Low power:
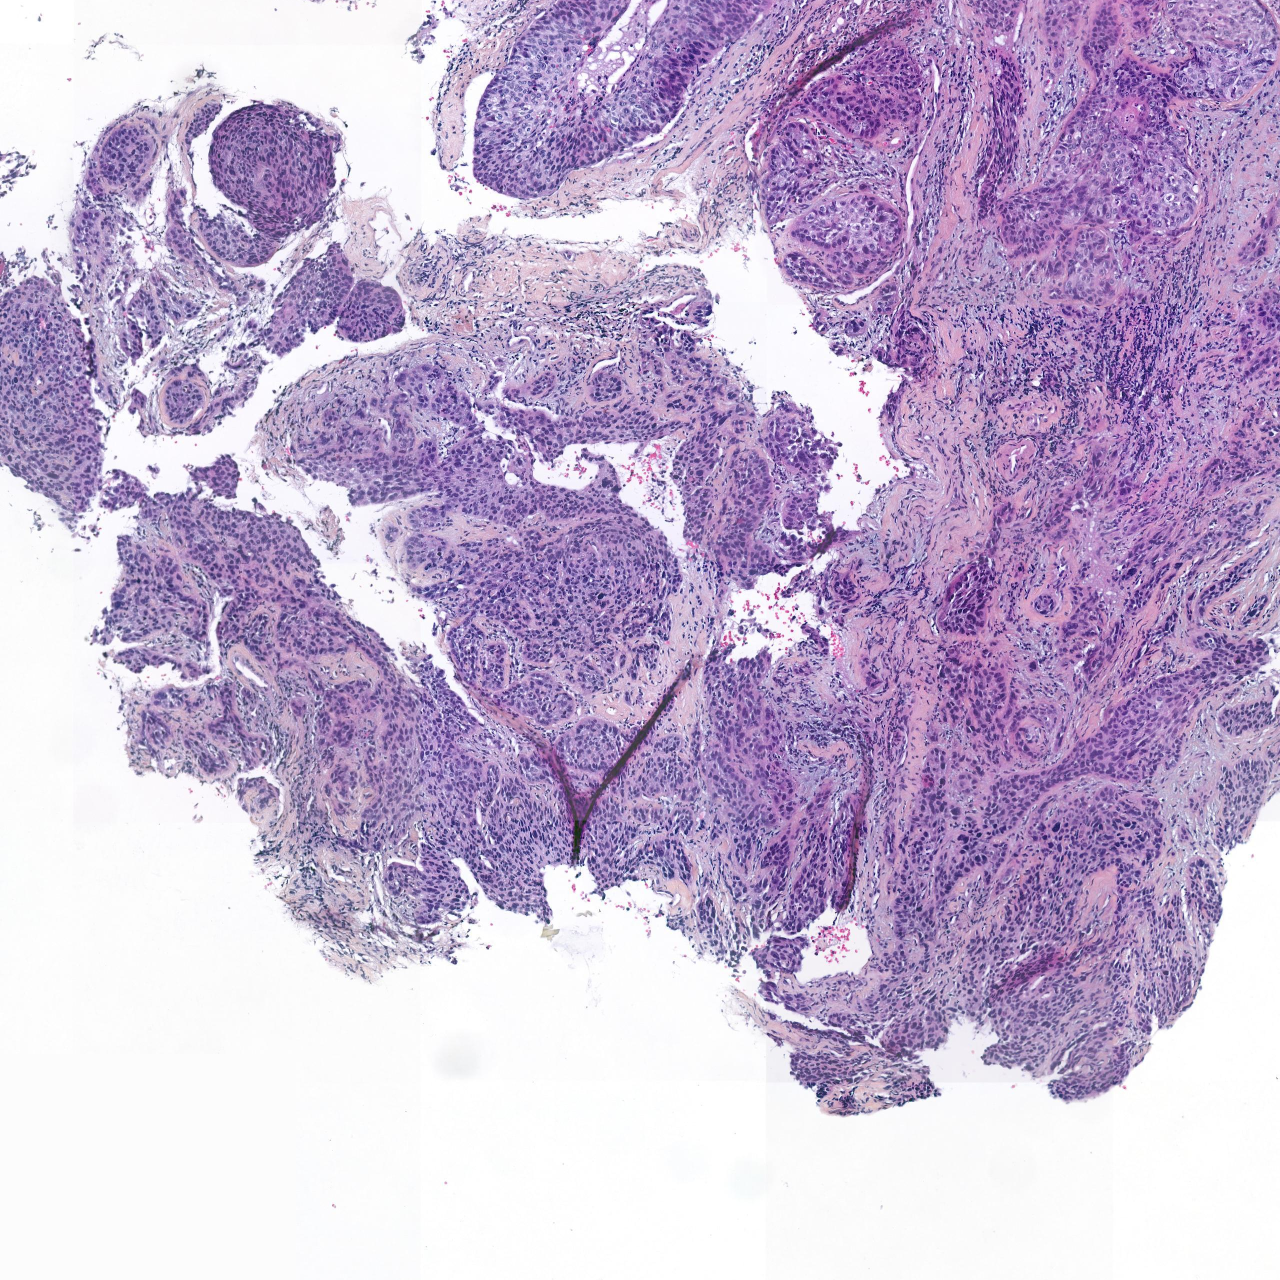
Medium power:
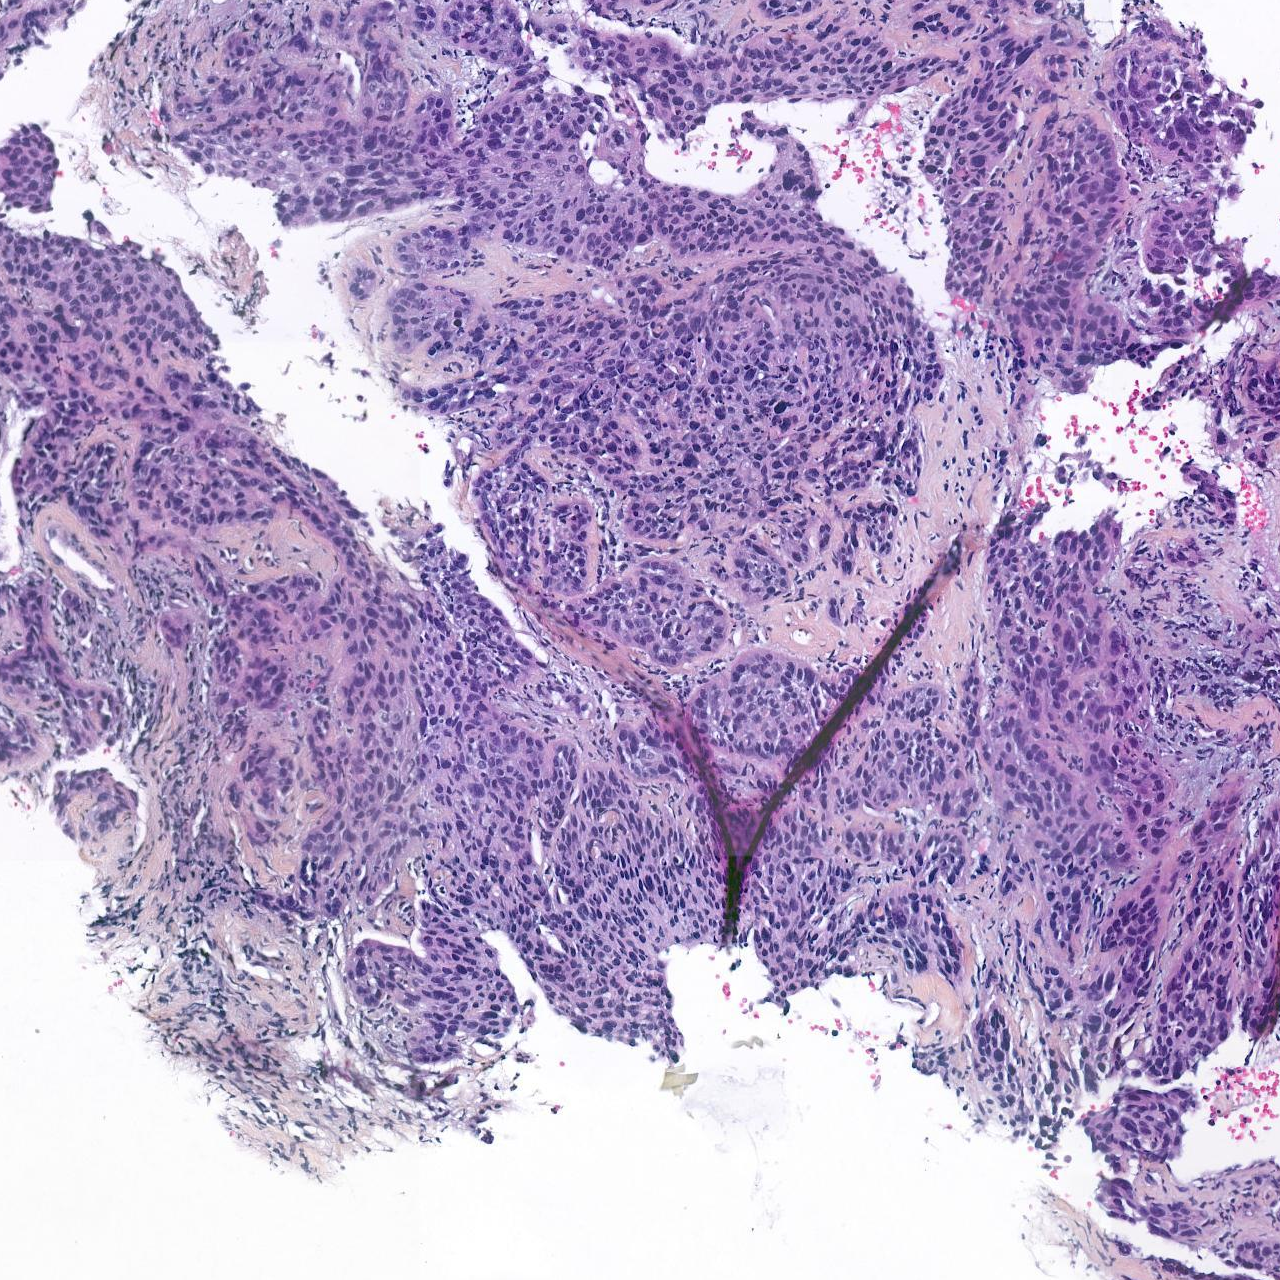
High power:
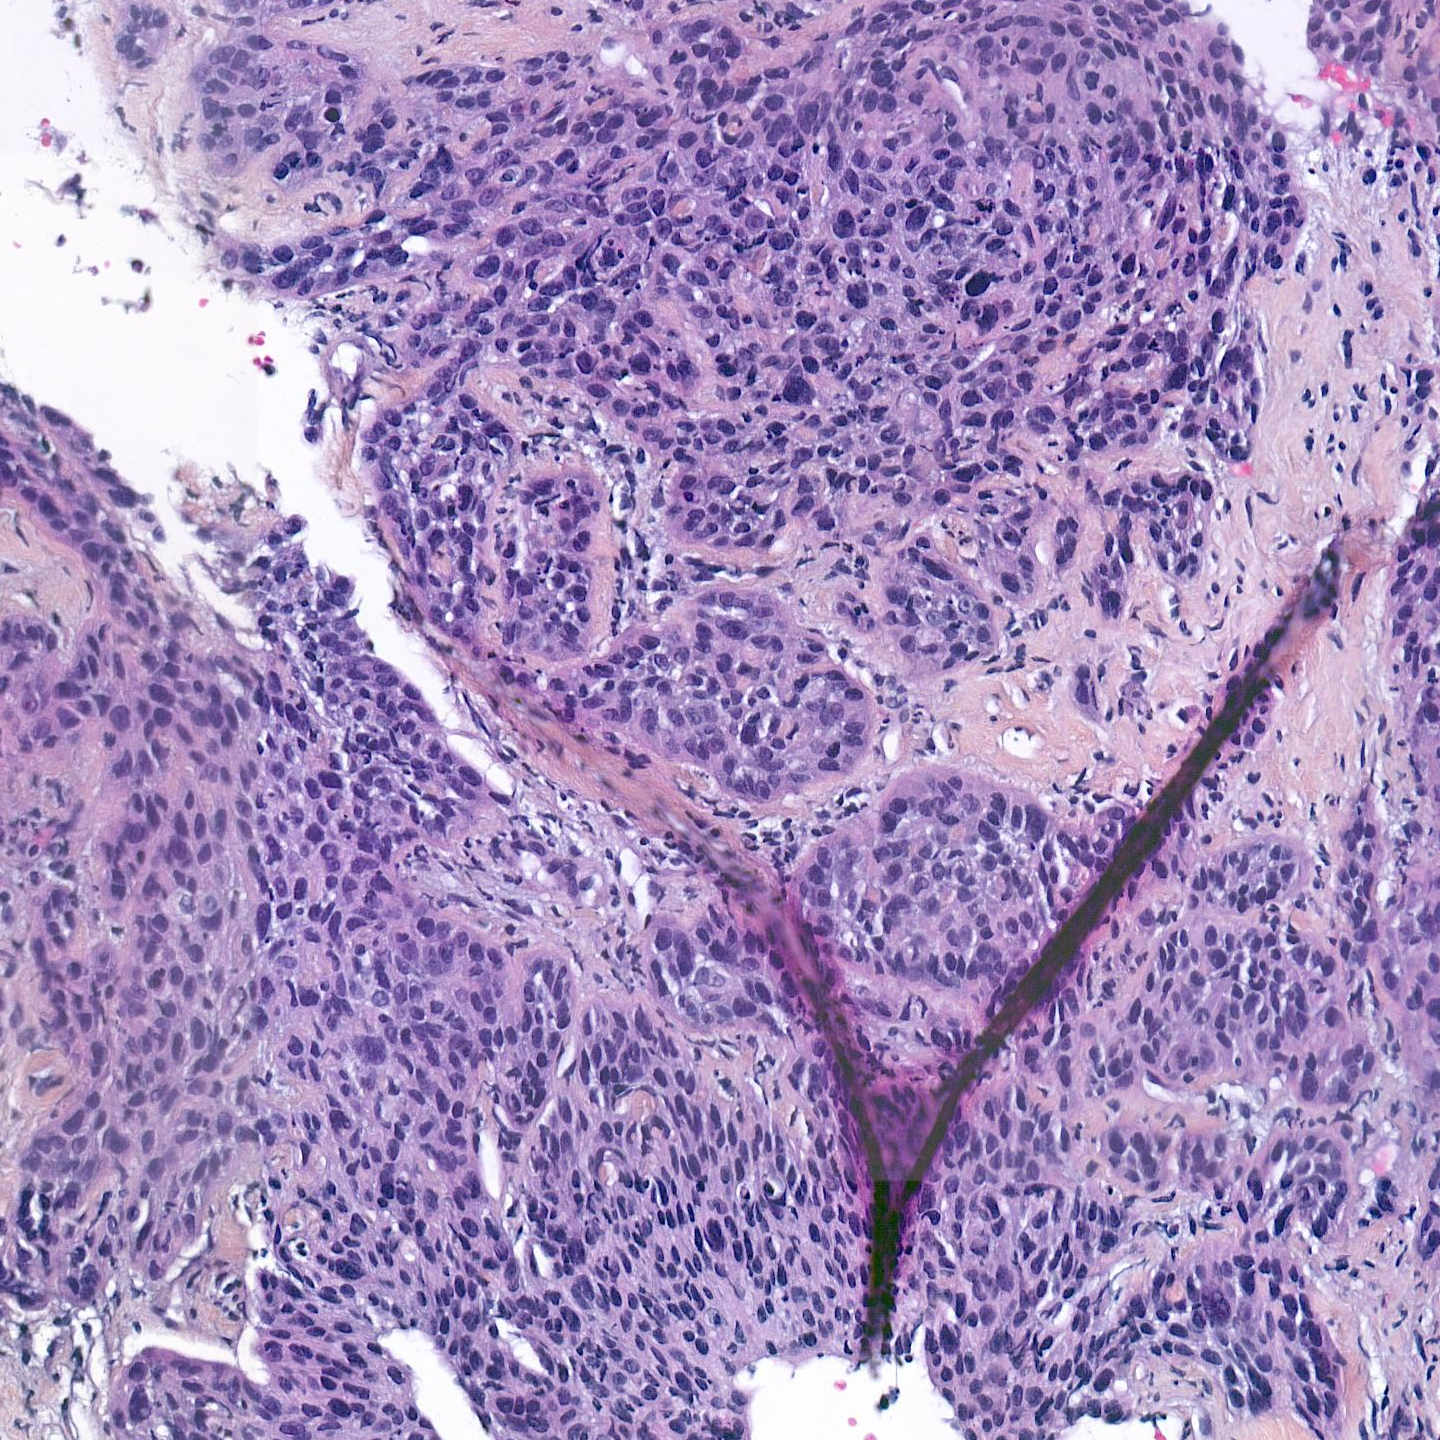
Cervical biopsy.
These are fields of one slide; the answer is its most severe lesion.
Invasive squamous carcinoma.